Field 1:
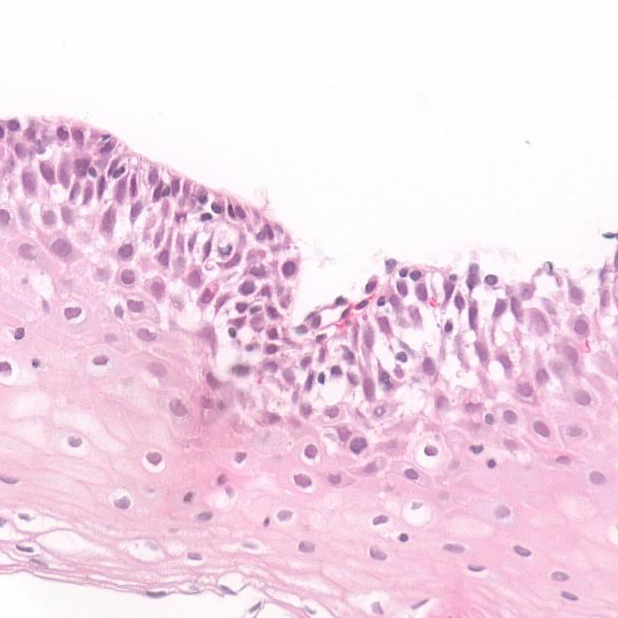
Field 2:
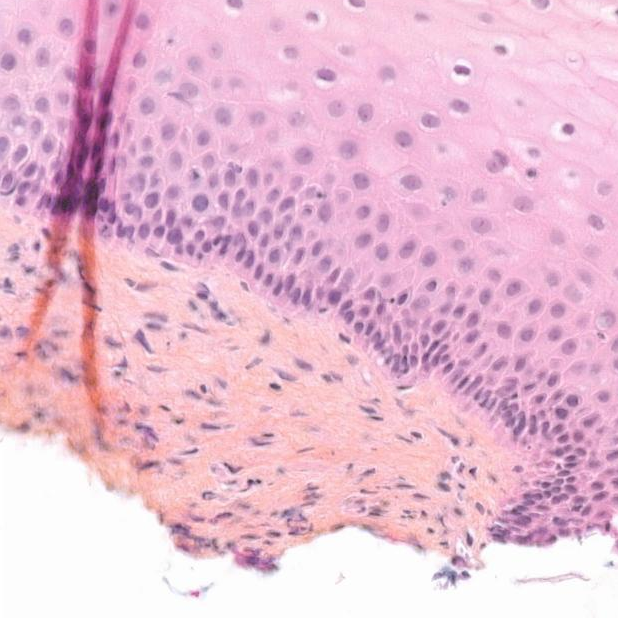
Biopsy of the uterine cervix.
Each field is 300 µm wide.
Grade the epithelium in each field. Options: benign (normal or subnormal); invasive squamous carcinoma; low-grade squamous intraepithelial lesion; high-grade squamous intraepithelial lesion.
Field 1: benign (normal or subnormal).
Field 2: benign (normal or subnormal).